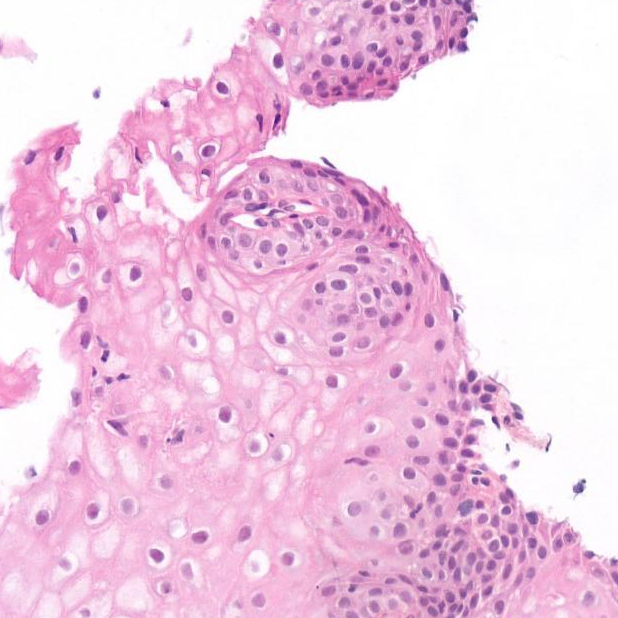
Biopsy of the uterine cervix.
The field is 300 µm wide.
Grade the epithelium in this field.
Benign (normal or subnormal).